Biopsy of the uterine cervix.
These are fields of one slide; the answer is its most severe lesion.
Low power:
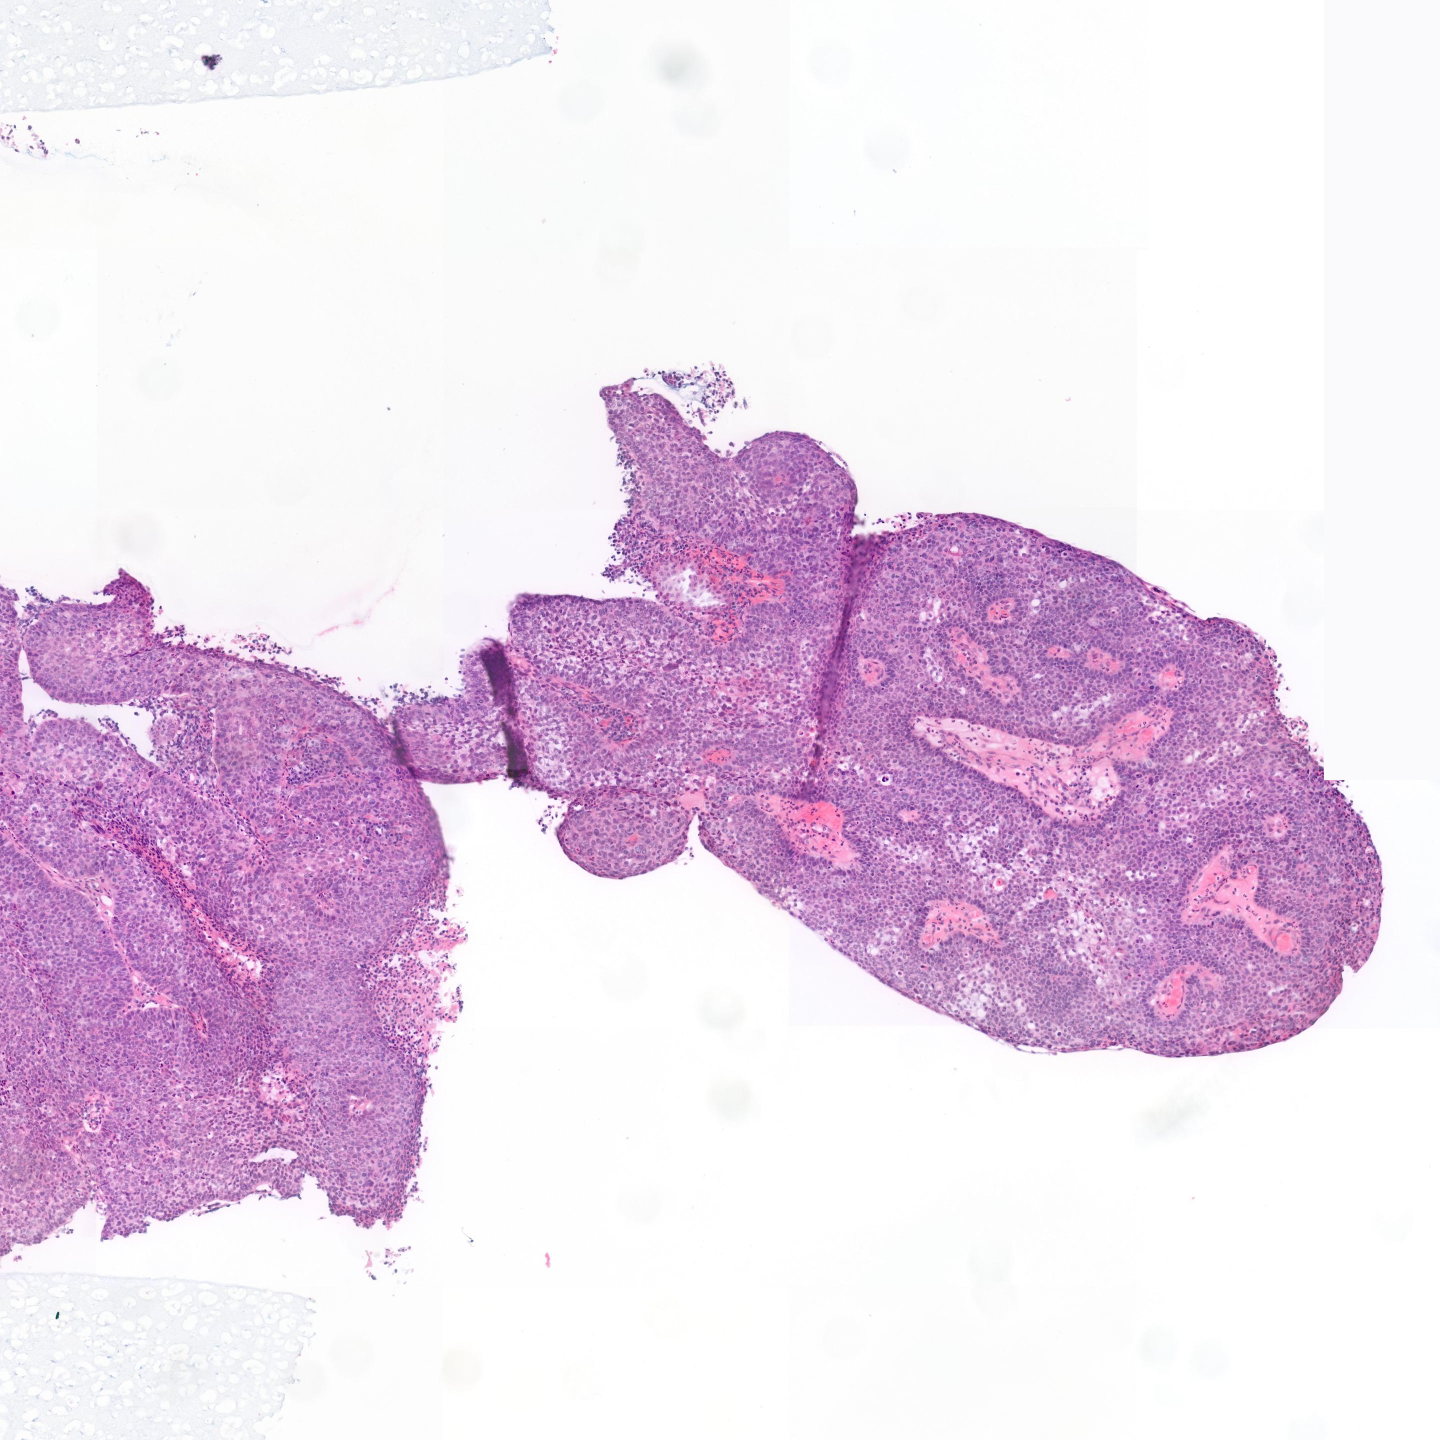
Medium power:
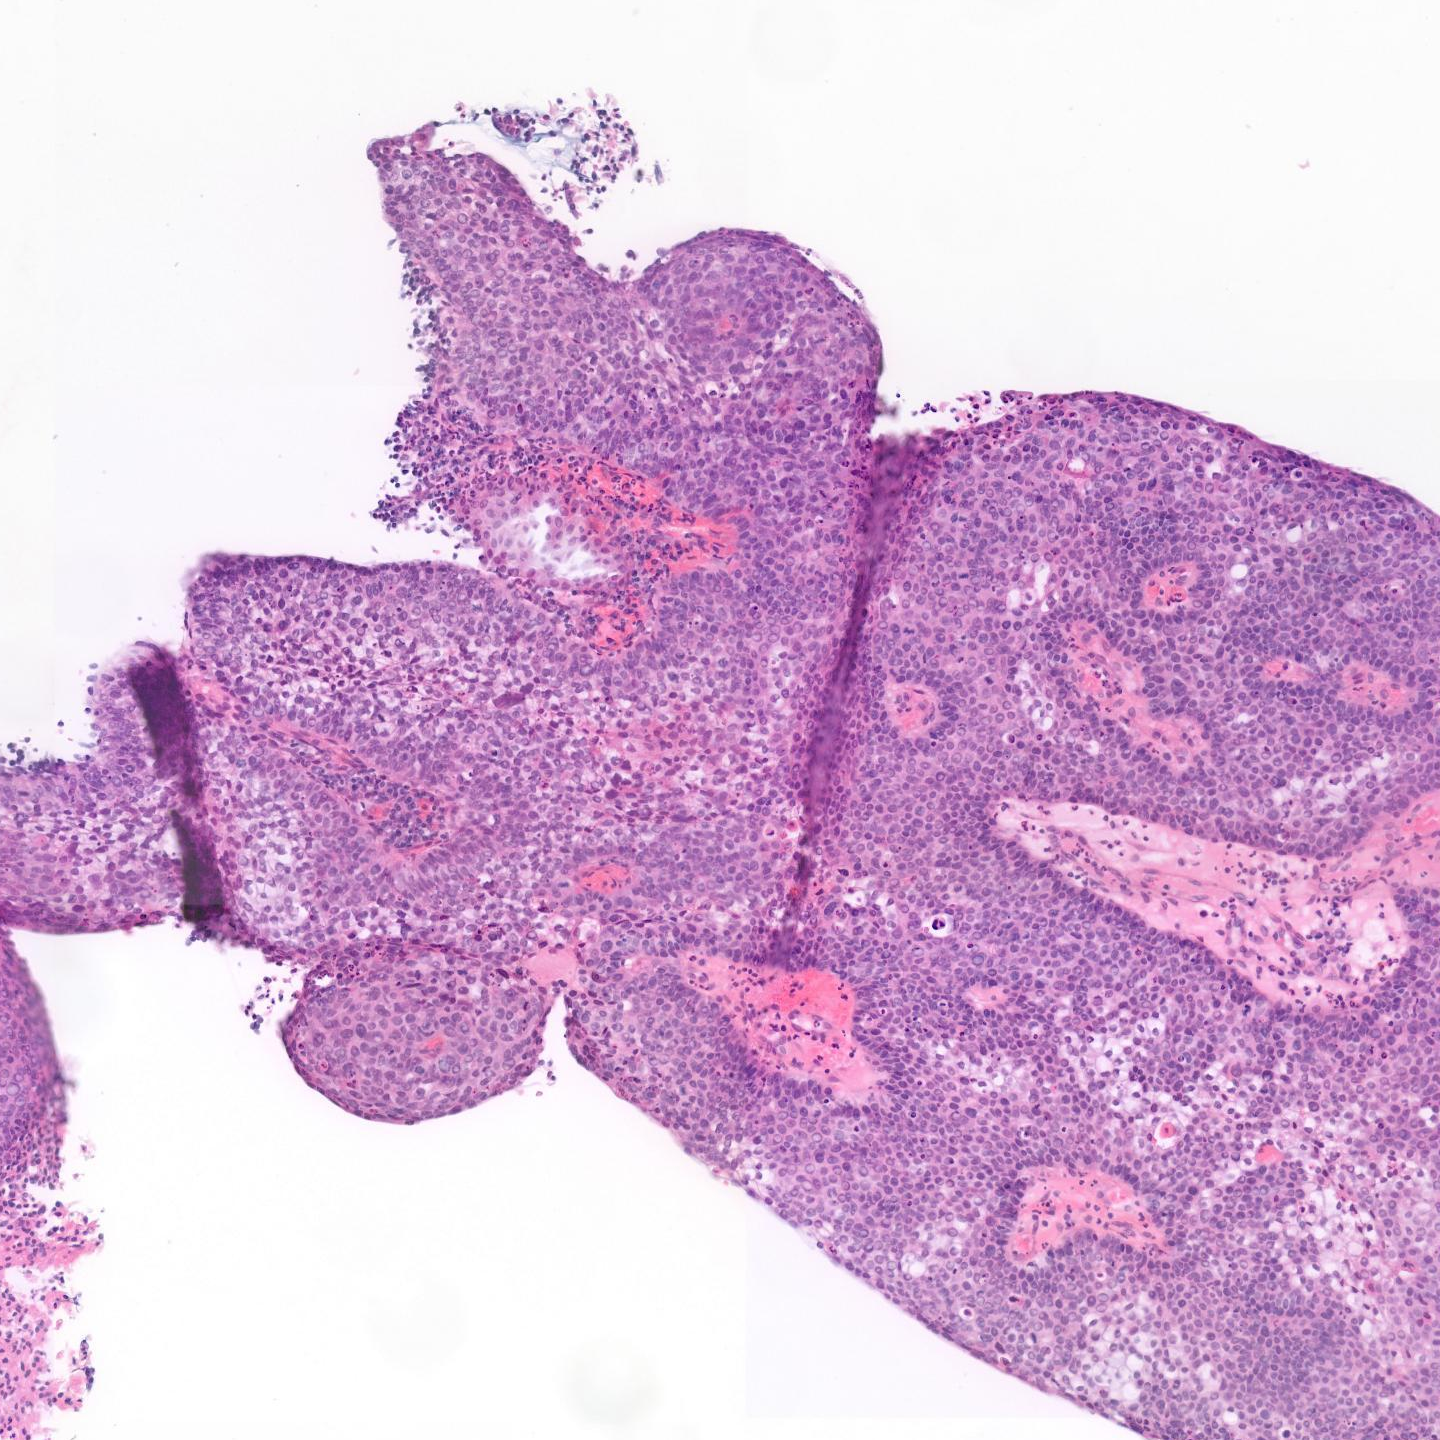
Most severe finding on the slide: invasive squamous carcinoma.